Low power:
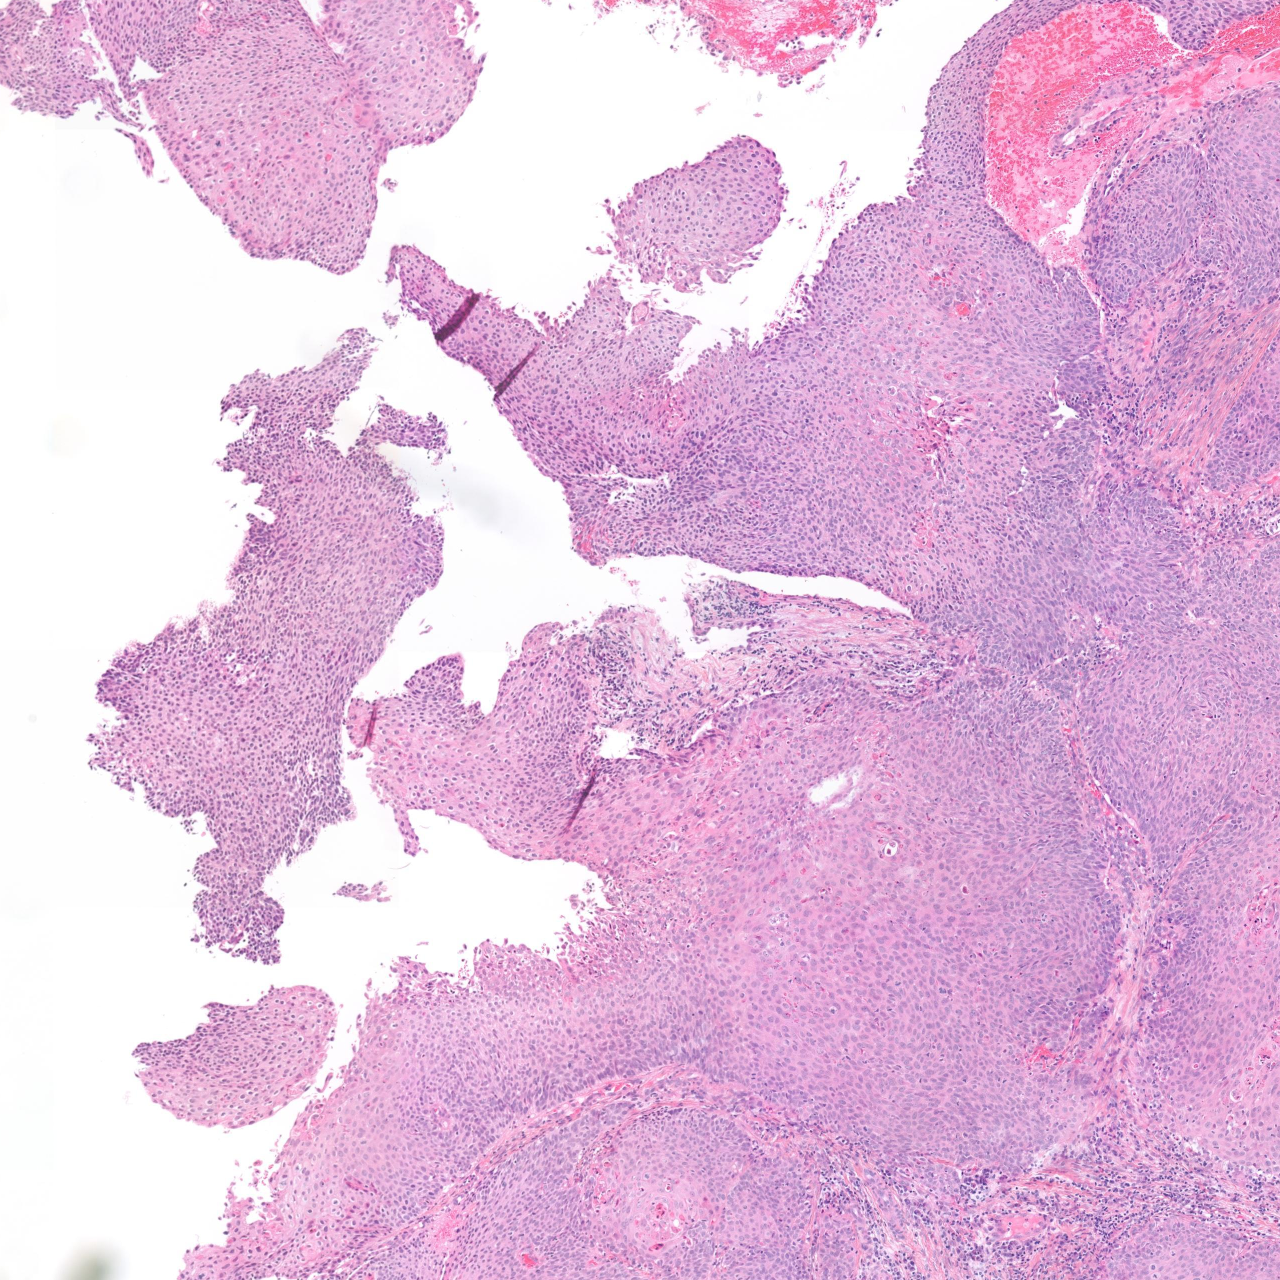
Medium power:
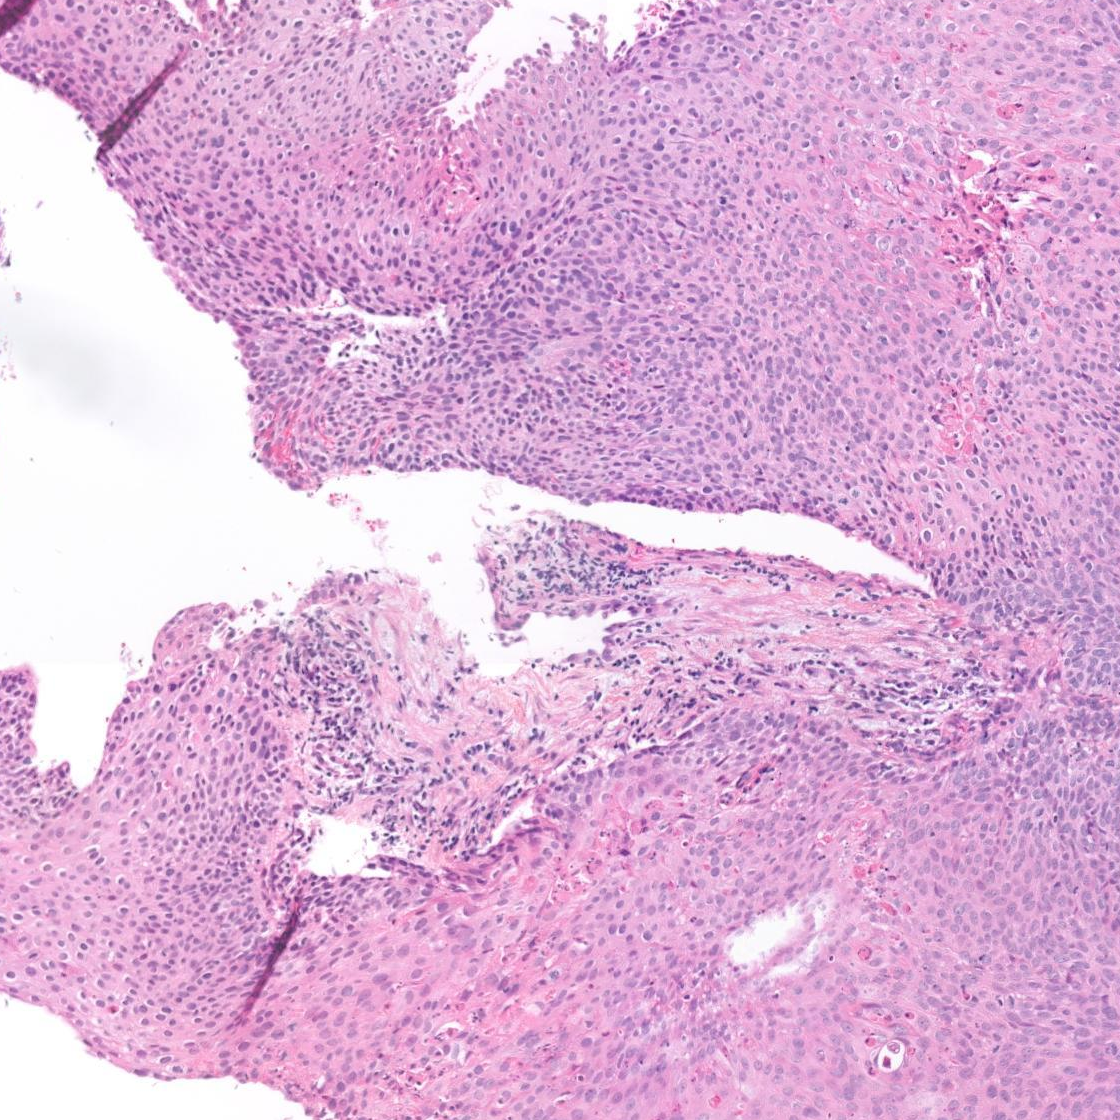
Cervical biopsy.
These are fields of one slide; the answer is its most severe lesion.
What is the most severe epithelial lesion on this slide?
Slide grade: invasive squamous carcinoma.